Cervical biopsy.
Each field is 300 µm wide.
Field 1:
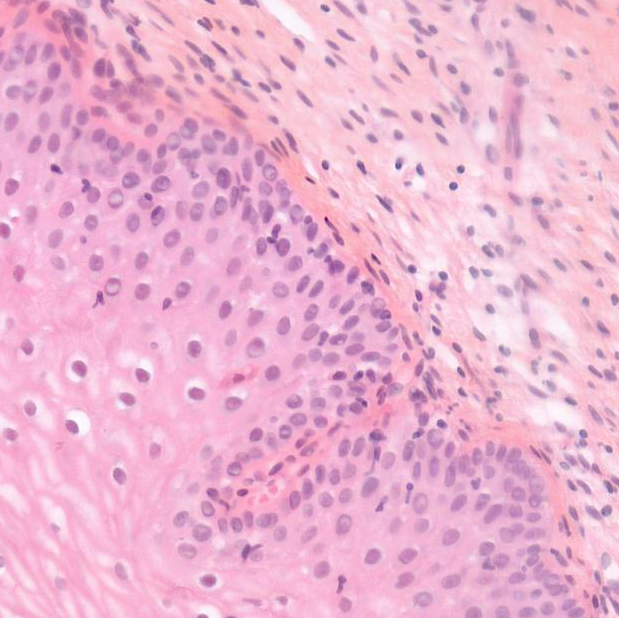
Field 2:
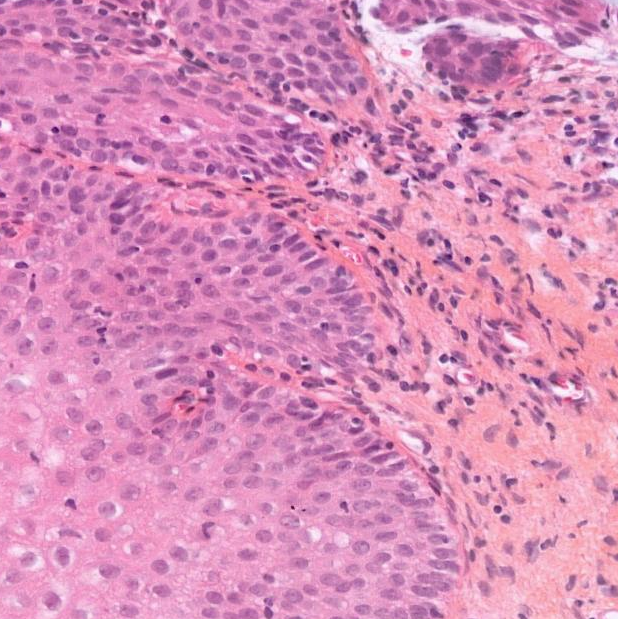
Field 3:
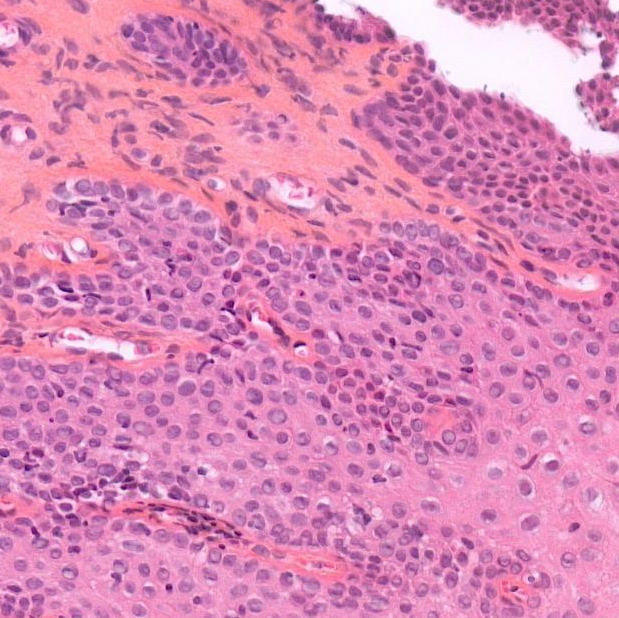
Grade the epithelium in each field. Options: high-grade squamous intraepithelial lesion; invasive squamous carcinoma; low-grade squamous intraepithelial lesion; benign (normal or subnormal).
Field 1: benign (normal or subnormal).
Field 2: benign (normal or subnormal).
Field 3: benign (normal or subnormal).